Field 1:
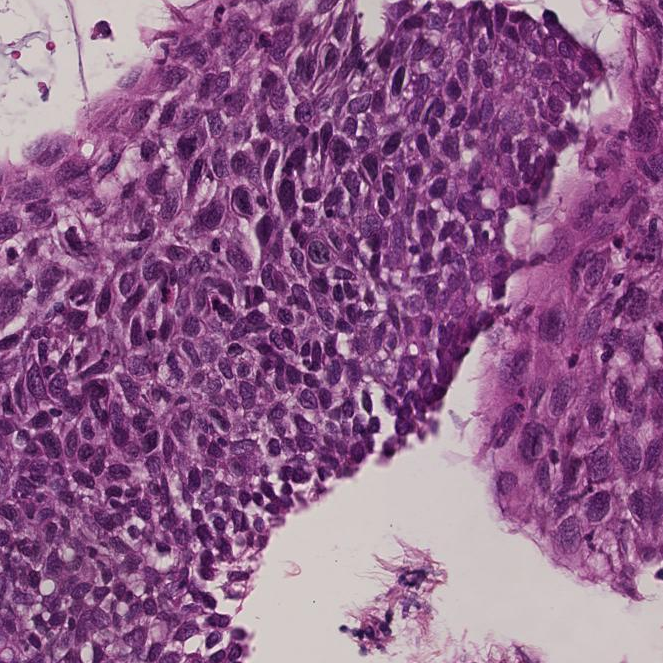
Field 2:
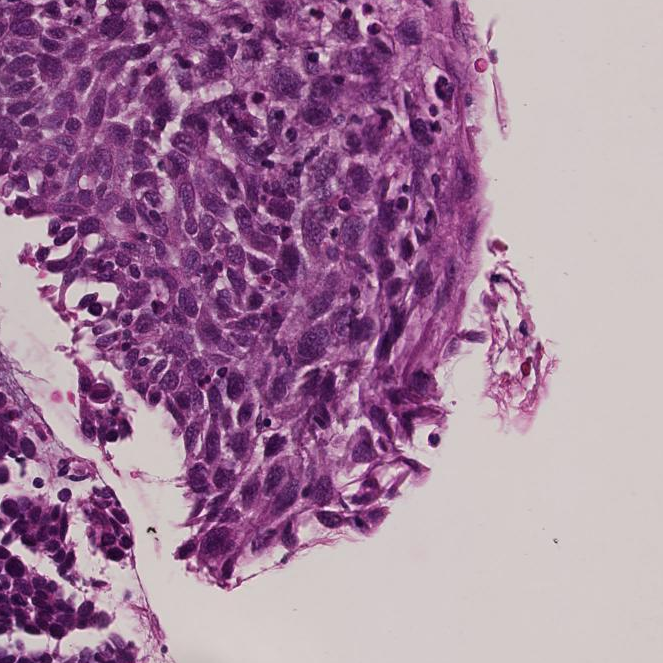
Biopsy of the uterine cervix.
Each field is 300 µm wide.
Field 1: high-grade squamous intraepithelial lesion.
Field 2: high-grade squamous intraepithelial lesion.